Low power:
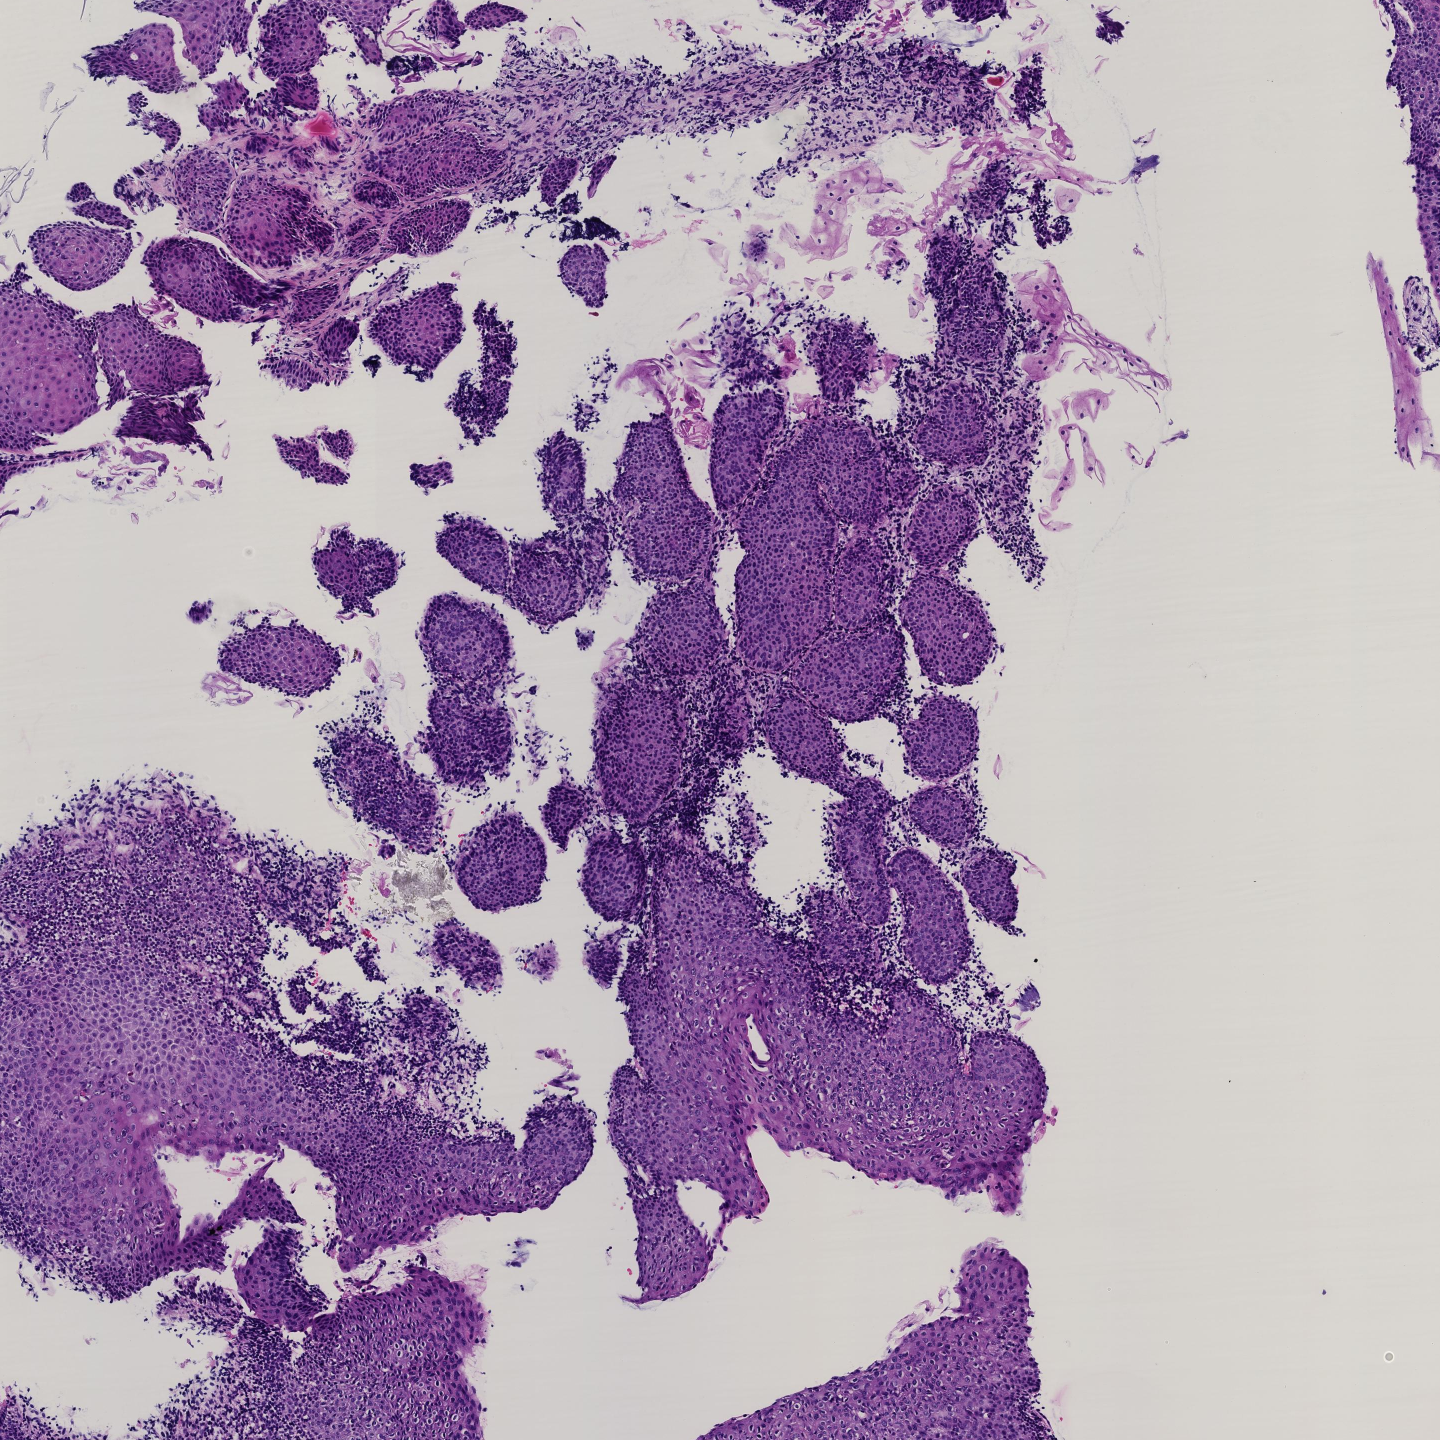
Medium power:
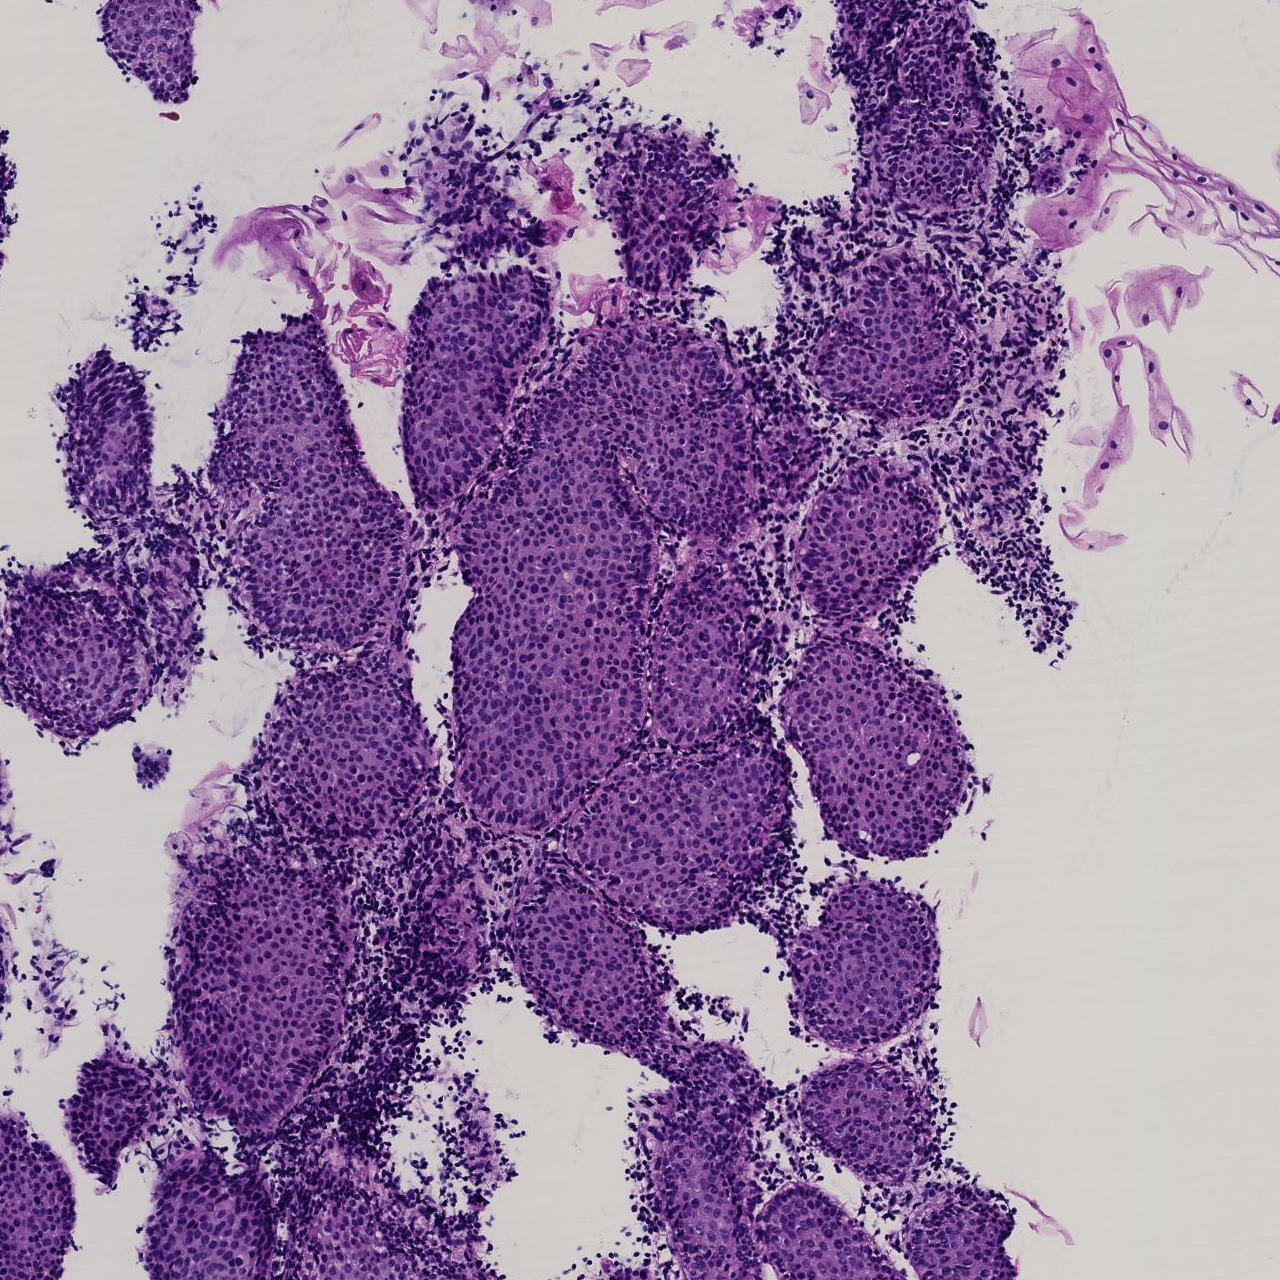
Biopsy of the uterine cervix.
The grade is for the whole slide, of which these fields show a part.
Most severe finding on the slide: invasive squamous carcinoma.